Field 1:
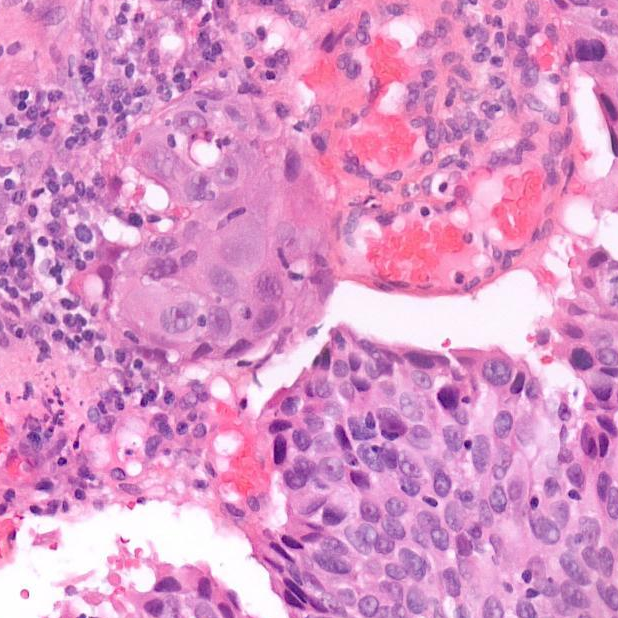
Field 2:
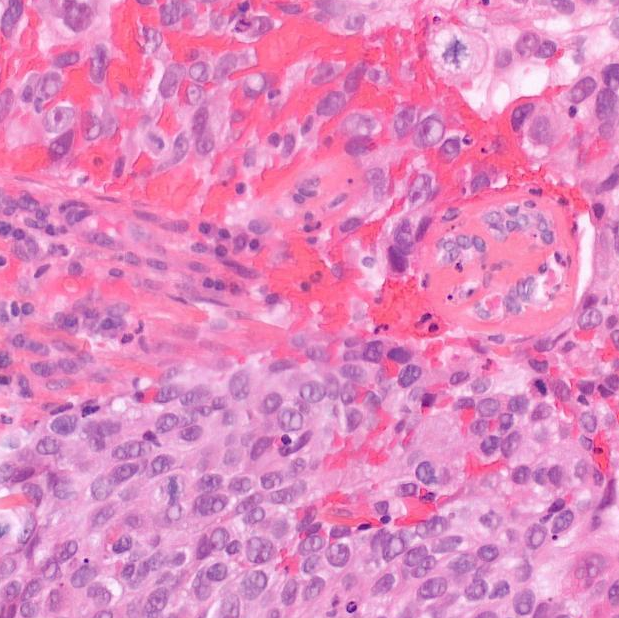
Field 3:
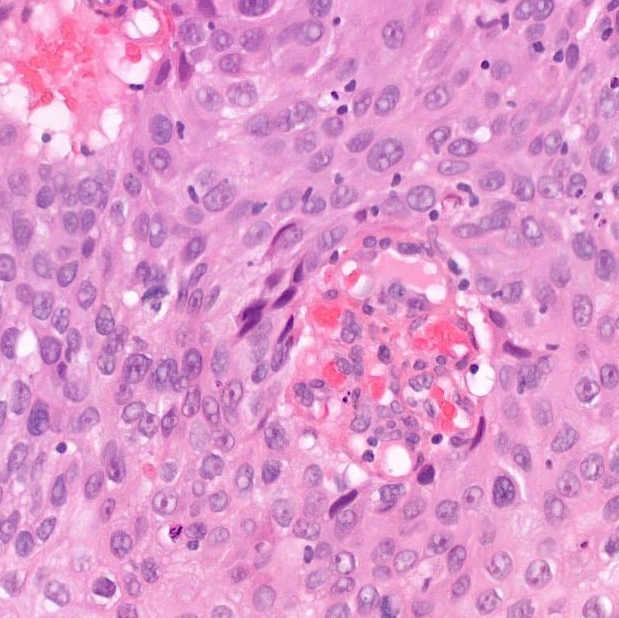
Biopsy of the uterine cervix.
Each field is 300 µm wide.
Field 1: invasive squamous carcinoma.
Field 2: invasive squamous carcinoma.
Field 3: invasive squamous carcinoma.